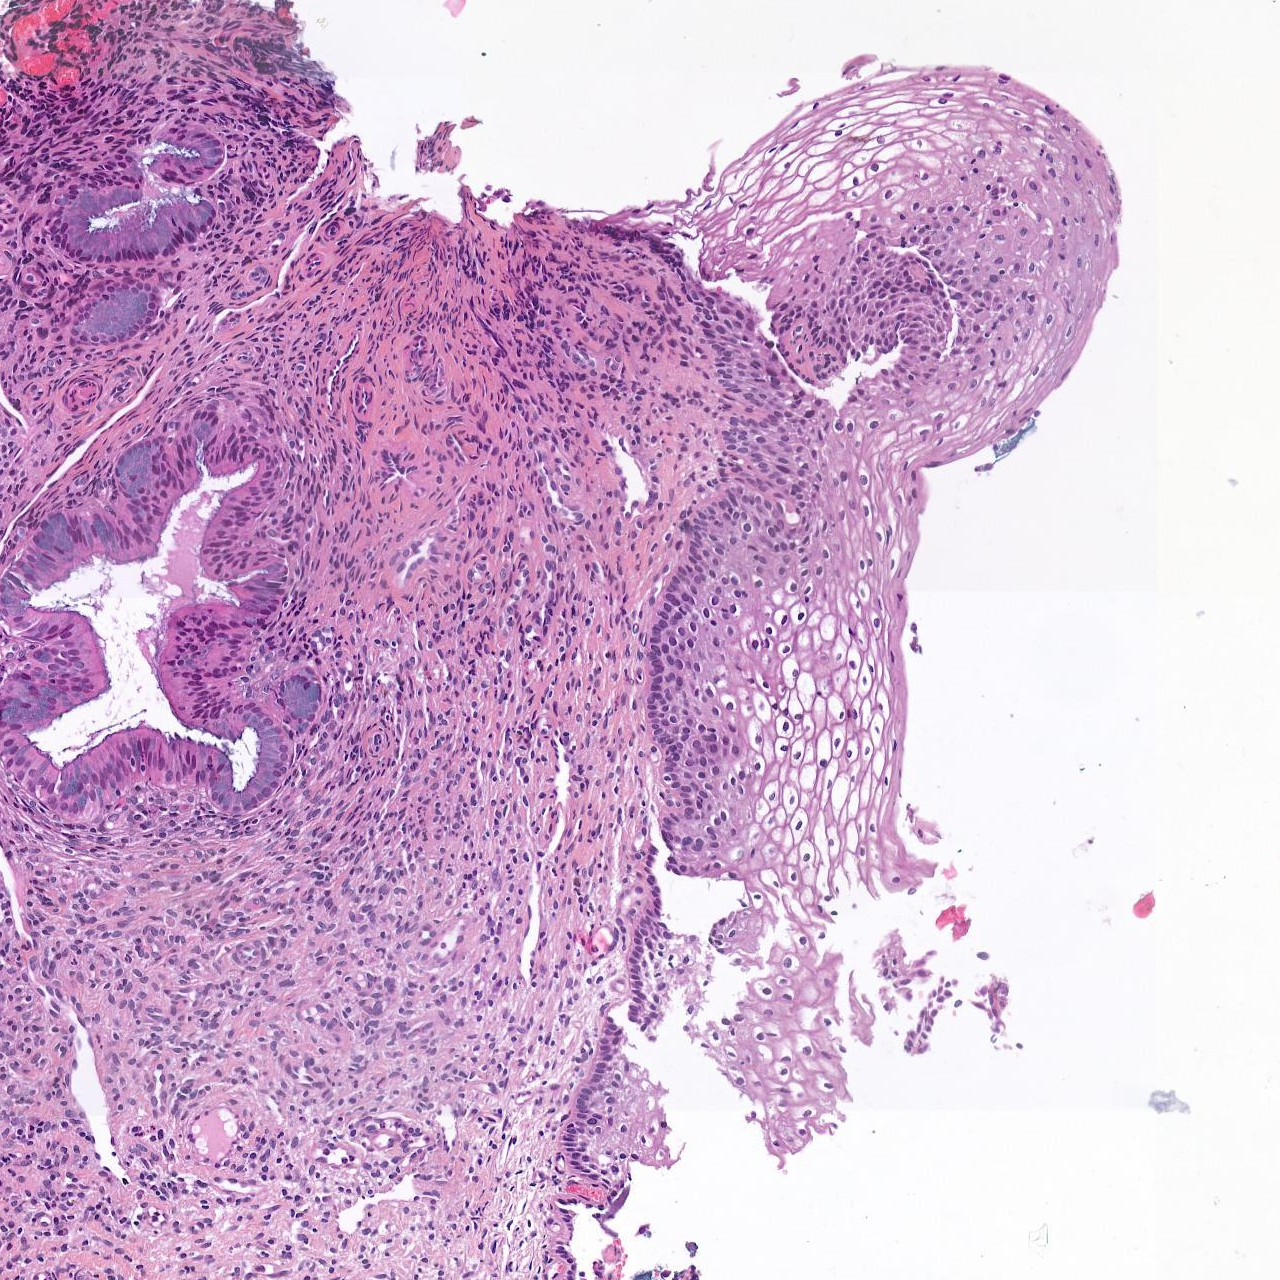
Cervical biopsy.
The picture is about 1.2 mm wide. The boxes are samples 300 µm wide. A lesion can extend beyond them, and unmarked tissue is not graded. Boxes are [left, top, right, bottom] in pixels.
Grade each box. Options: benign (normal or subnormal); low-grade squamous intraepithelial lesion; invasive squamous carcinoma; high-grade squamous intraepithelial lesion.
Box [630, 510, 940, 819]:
Benign (normal or subnormal).